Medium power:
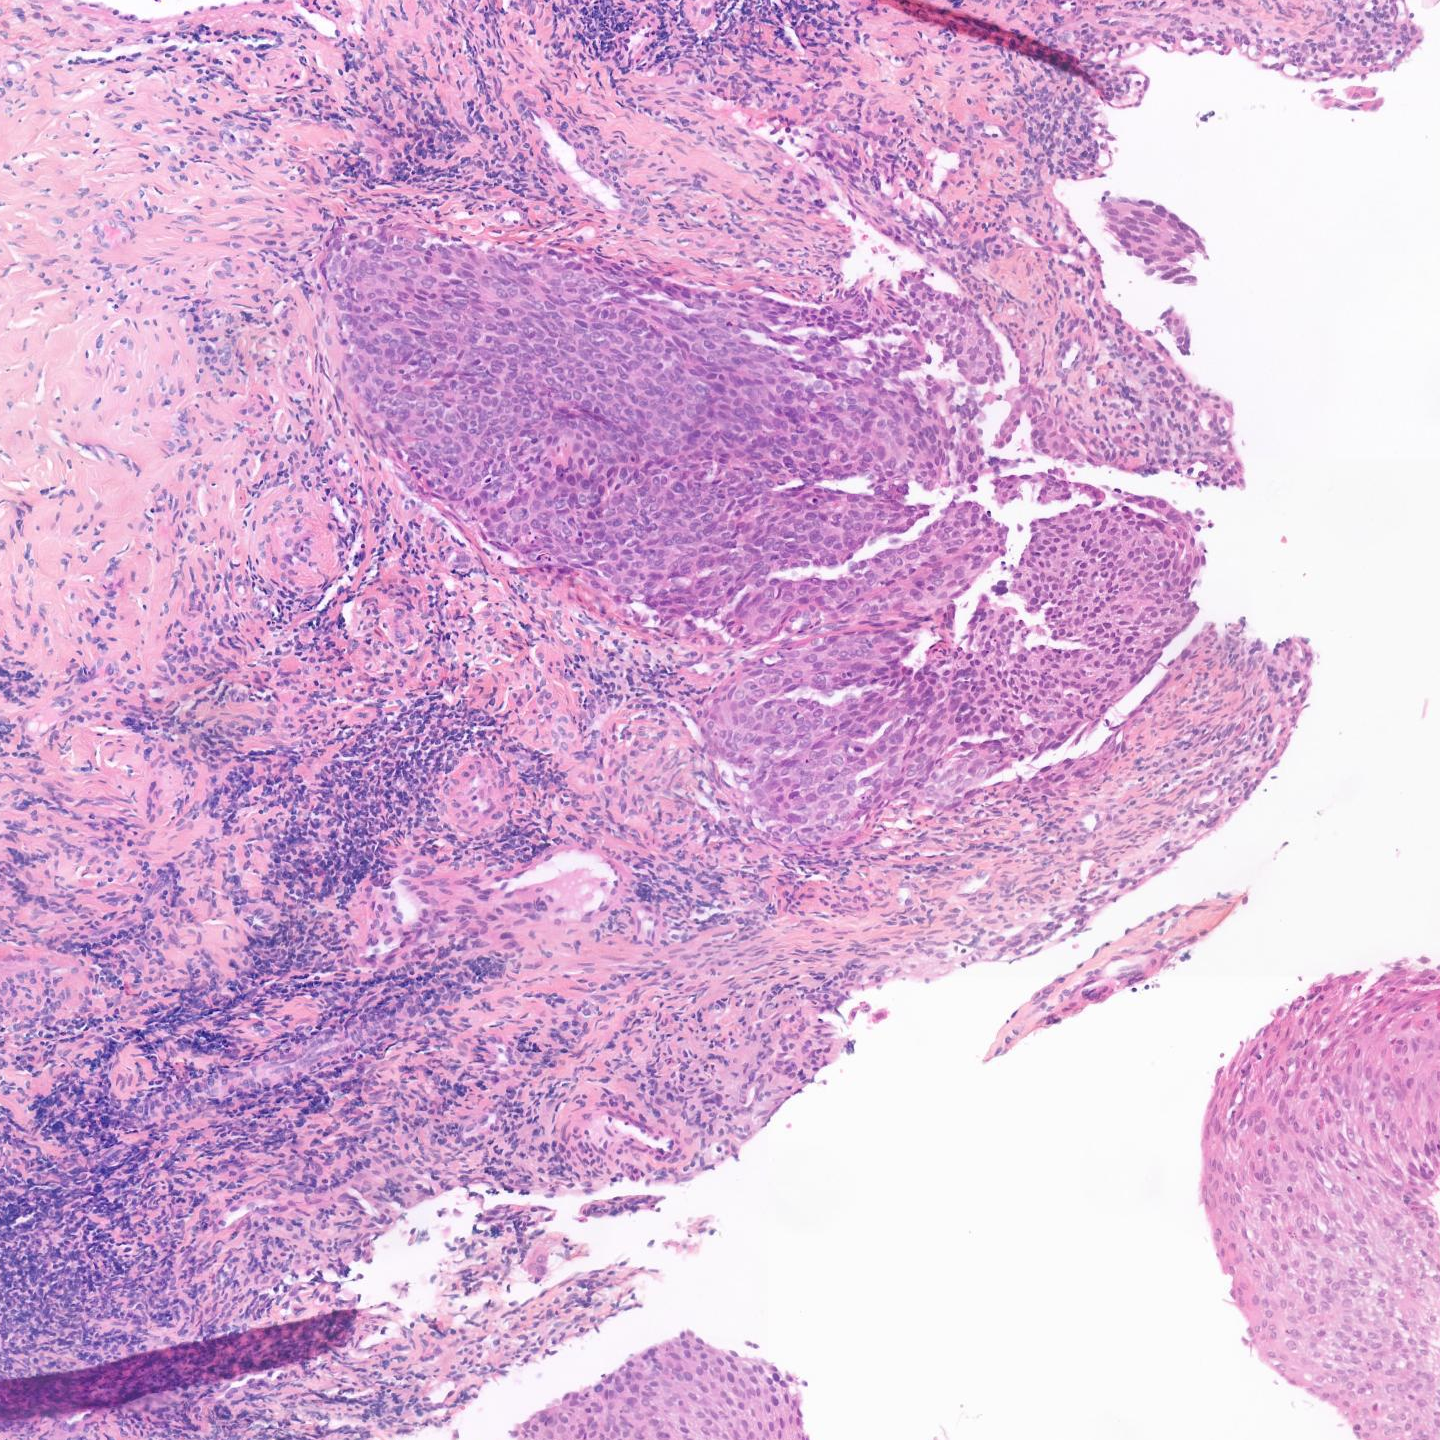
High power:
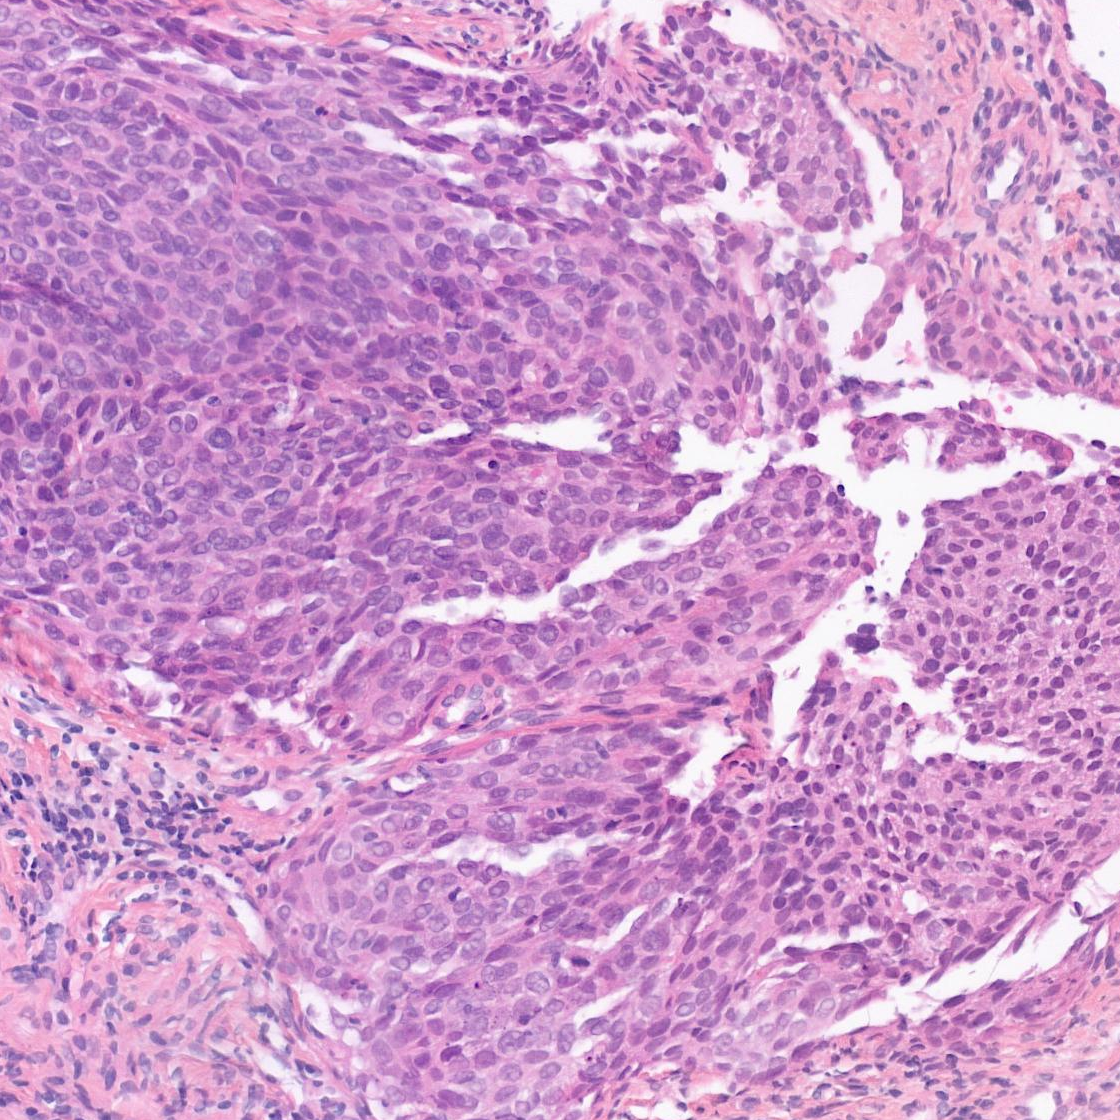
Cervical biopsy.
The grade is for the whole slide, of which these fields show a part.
Invasive squamous carcinoma.